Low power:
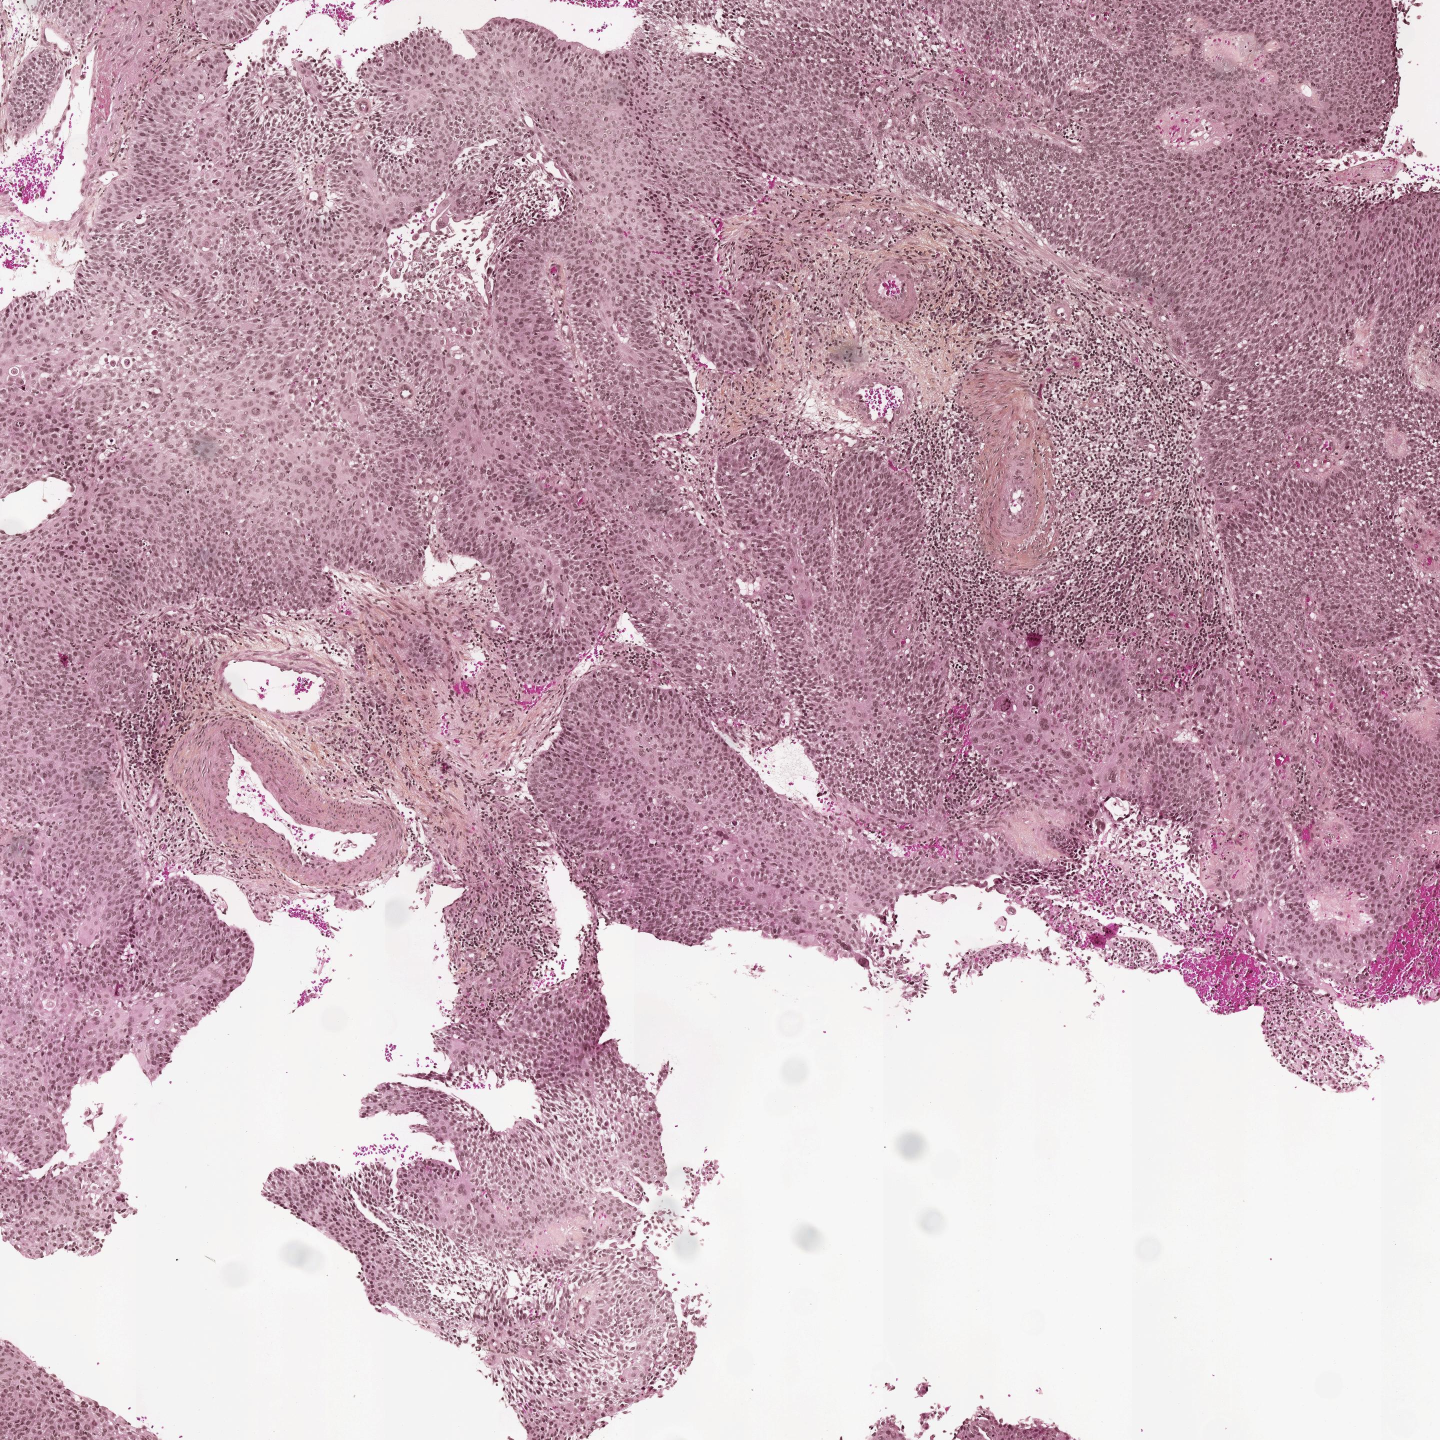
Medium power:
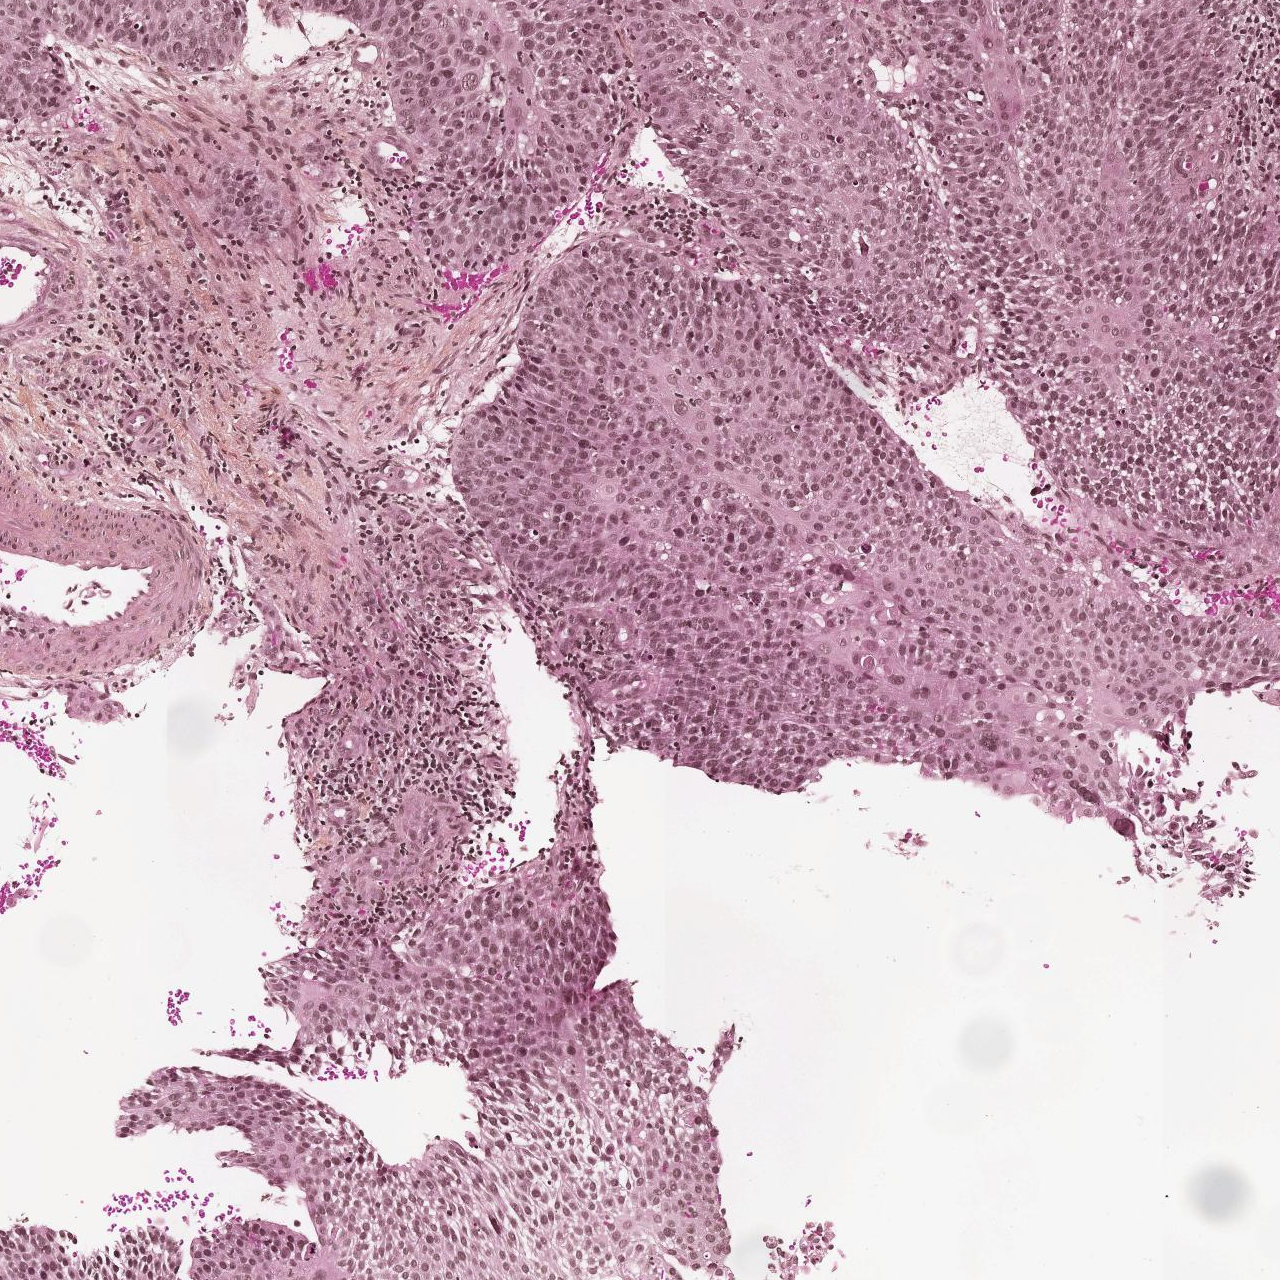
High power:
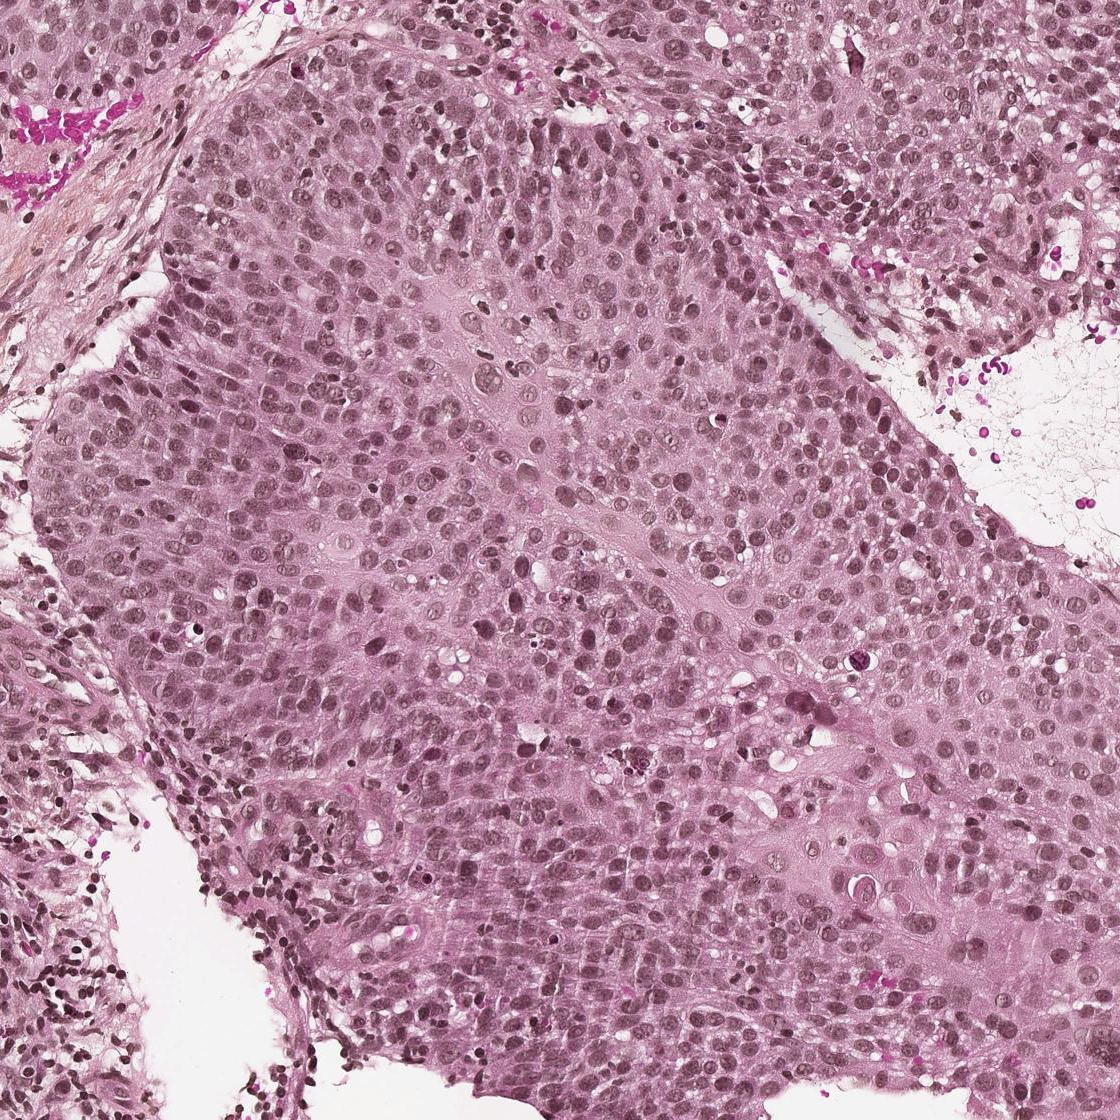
Biopsy of the uterine cervix.
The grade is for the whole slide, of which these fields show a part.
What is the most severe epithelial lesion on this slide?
Most severe finding on the slide: invasive squamous carcinoma.